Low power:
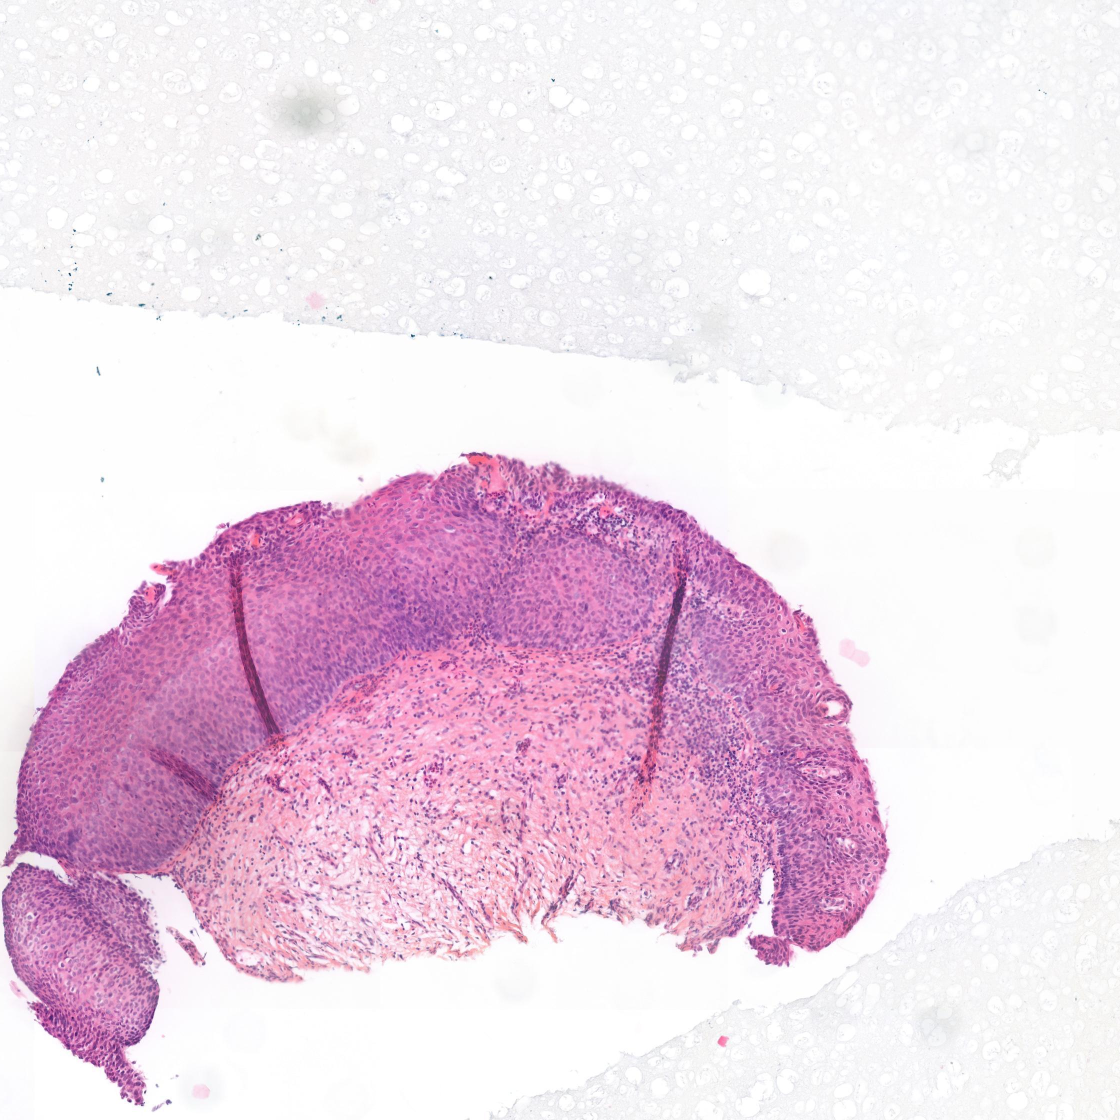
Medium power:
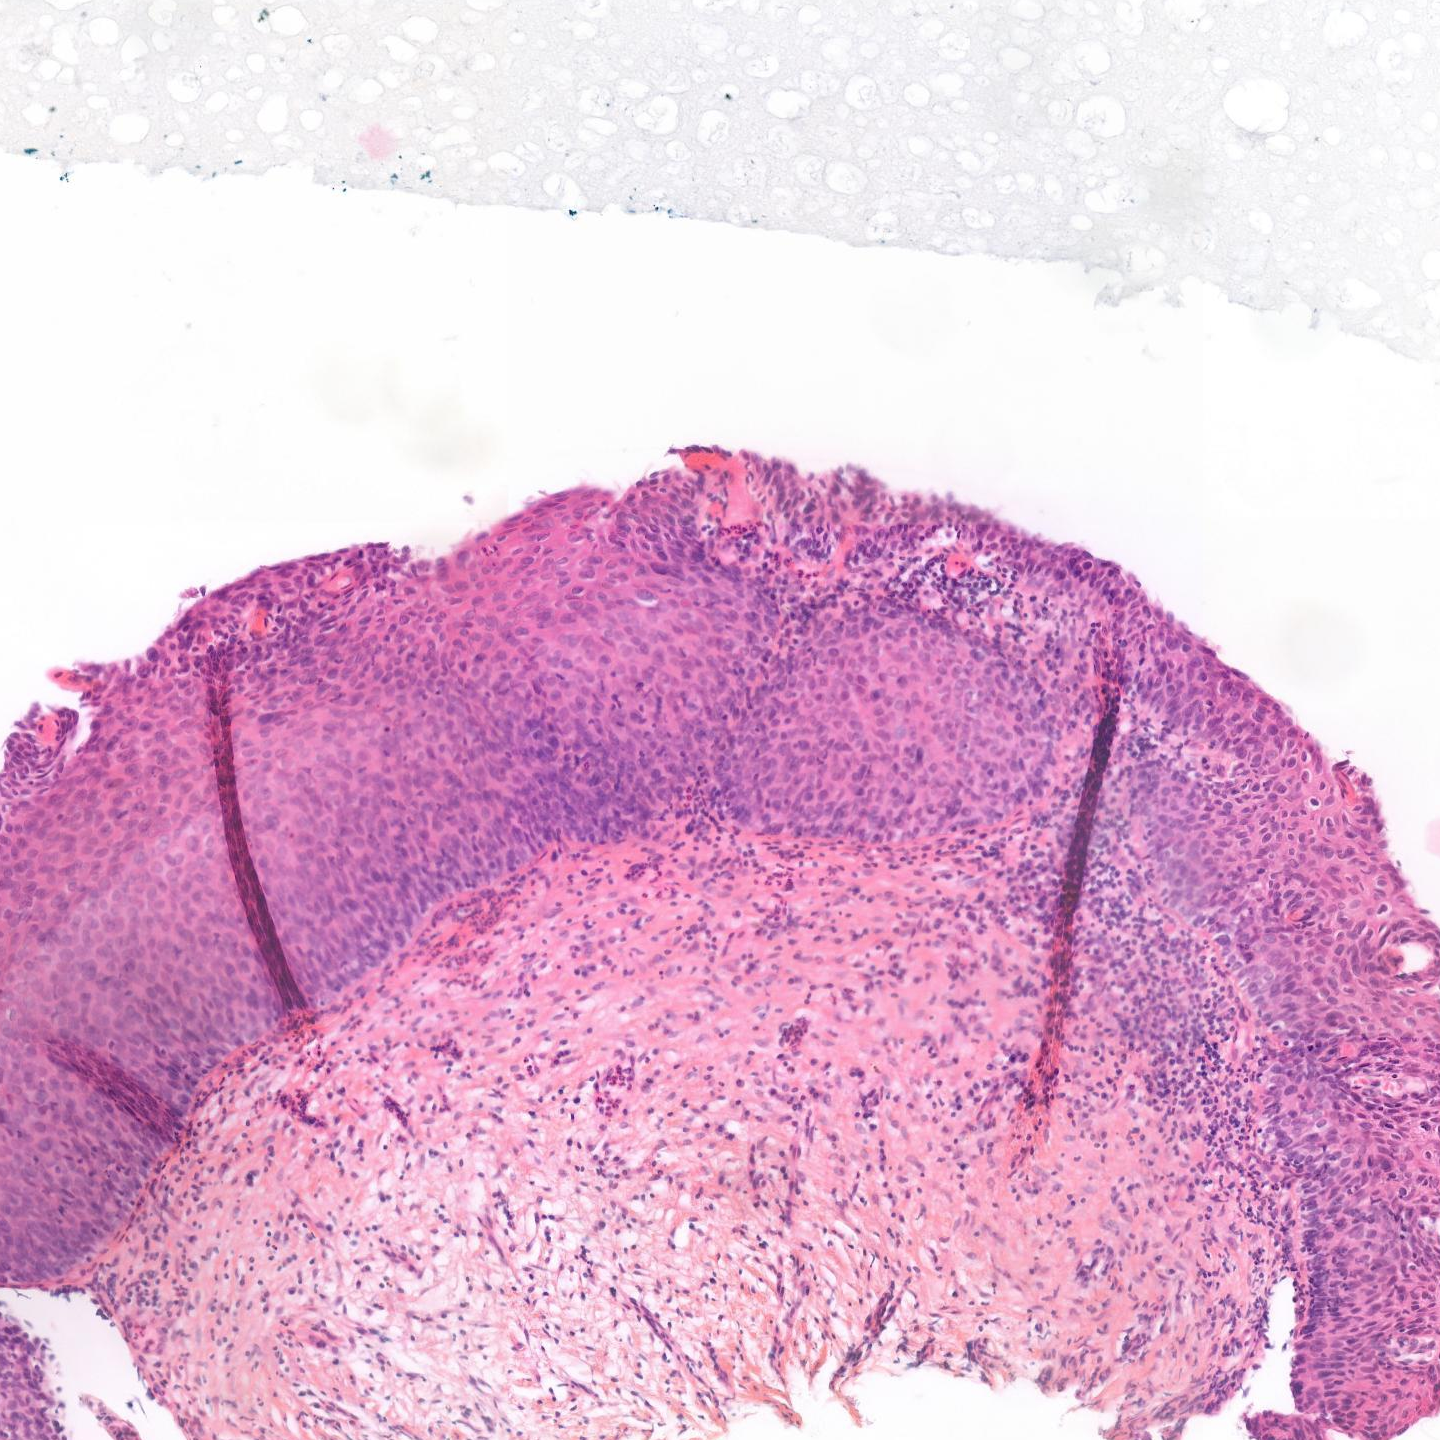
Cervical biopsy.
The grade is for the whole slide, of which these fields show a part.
Most severe finding on the slide: high-grade squamous intraepithelial lesion.